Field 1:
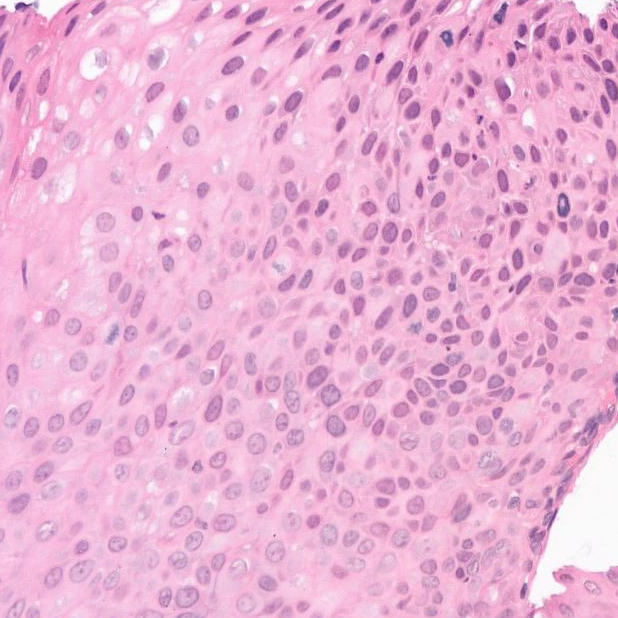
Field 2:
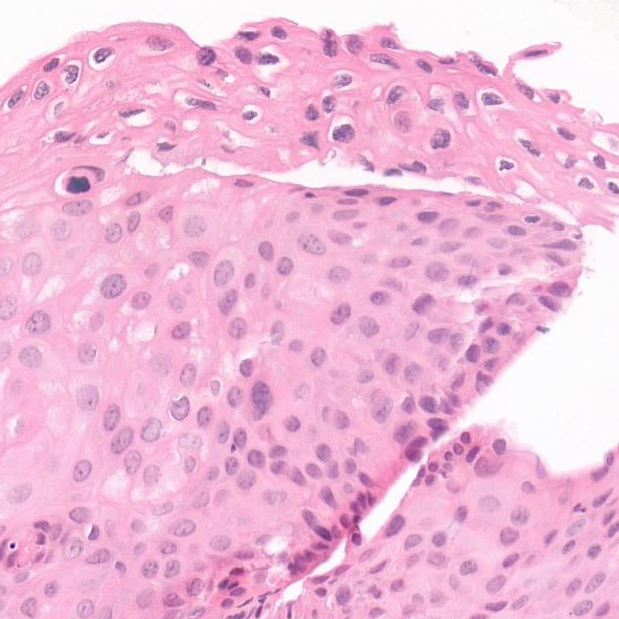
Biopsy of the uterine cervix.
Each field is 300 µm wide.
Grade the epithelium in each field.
Field 1: high-grade squamous intraepithelial lesion.
Field 2: high-grade squamous intraepithelial lesion.